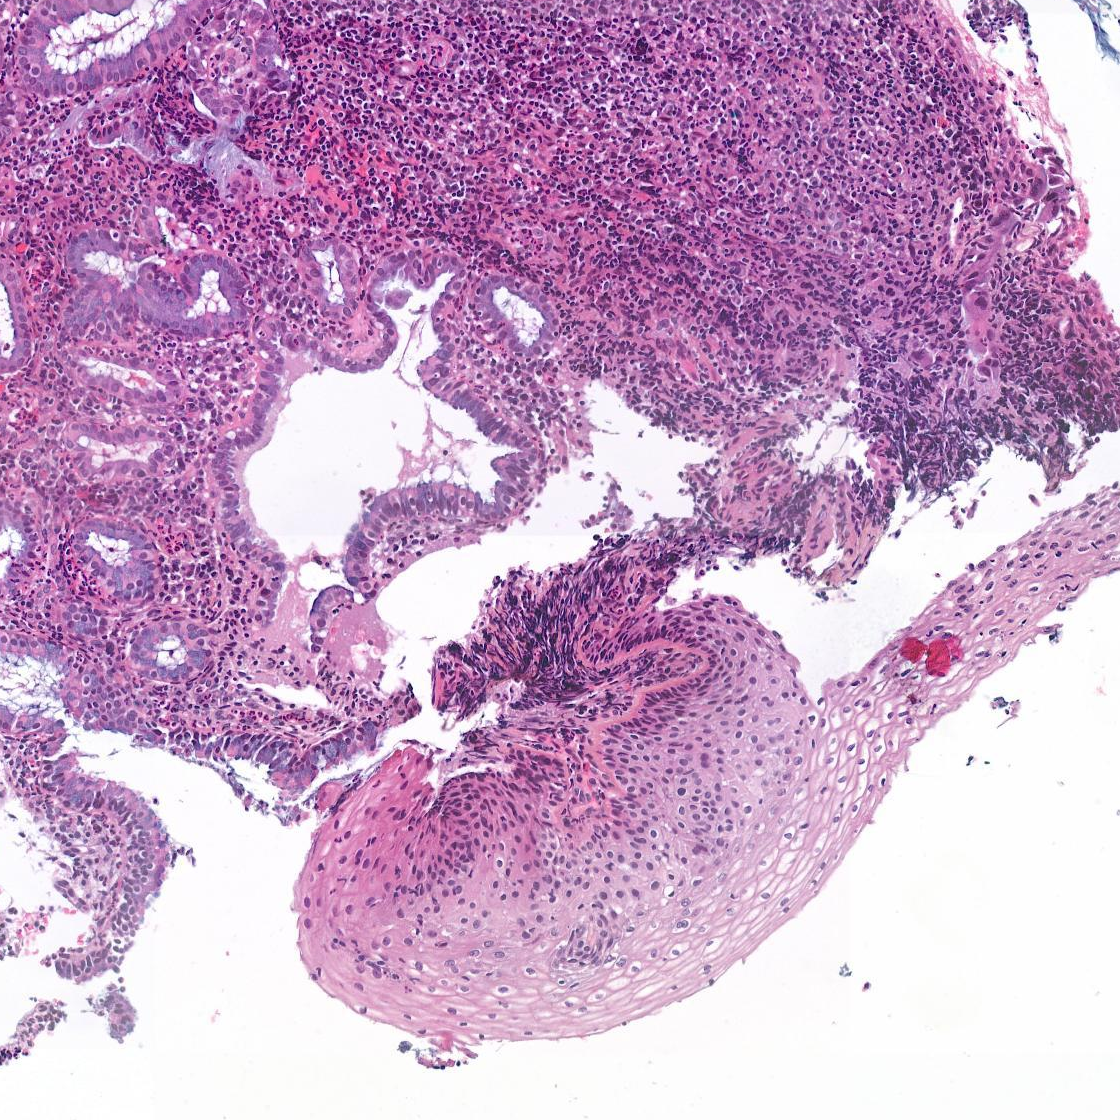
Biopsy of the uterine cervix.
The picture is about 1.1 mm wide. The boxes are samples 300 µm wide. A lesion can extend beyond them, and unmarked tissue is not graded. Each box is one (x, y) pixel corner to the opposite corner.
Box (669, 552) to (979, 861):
Benign.
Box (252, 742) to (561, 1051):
Benign.